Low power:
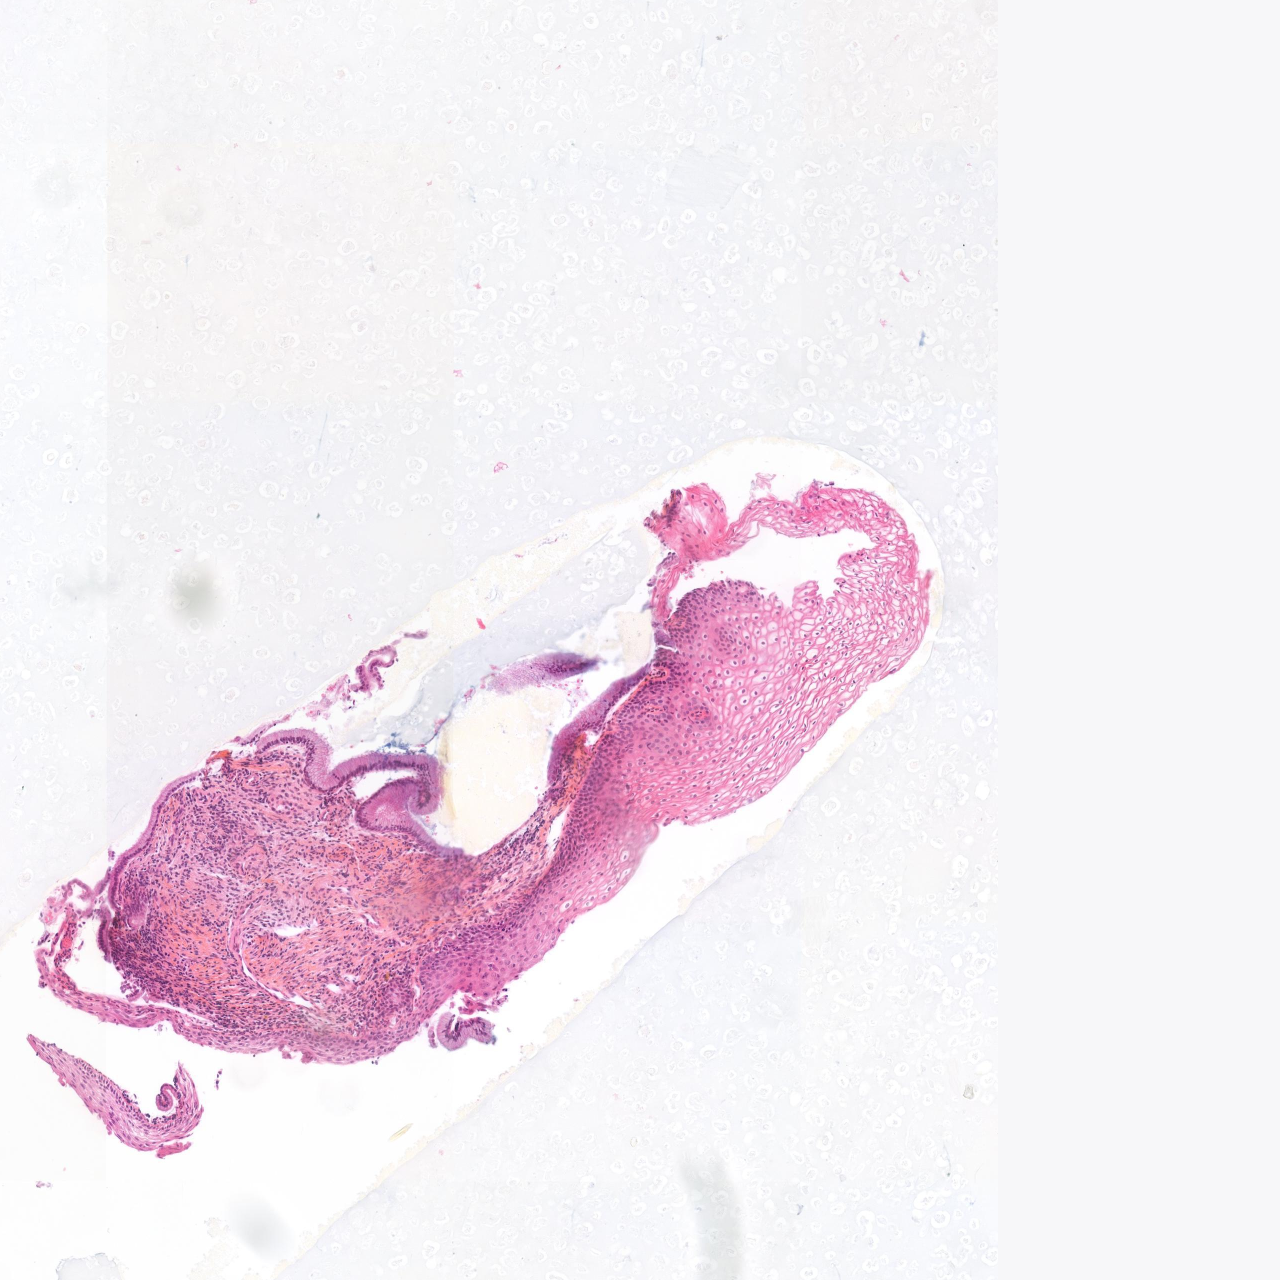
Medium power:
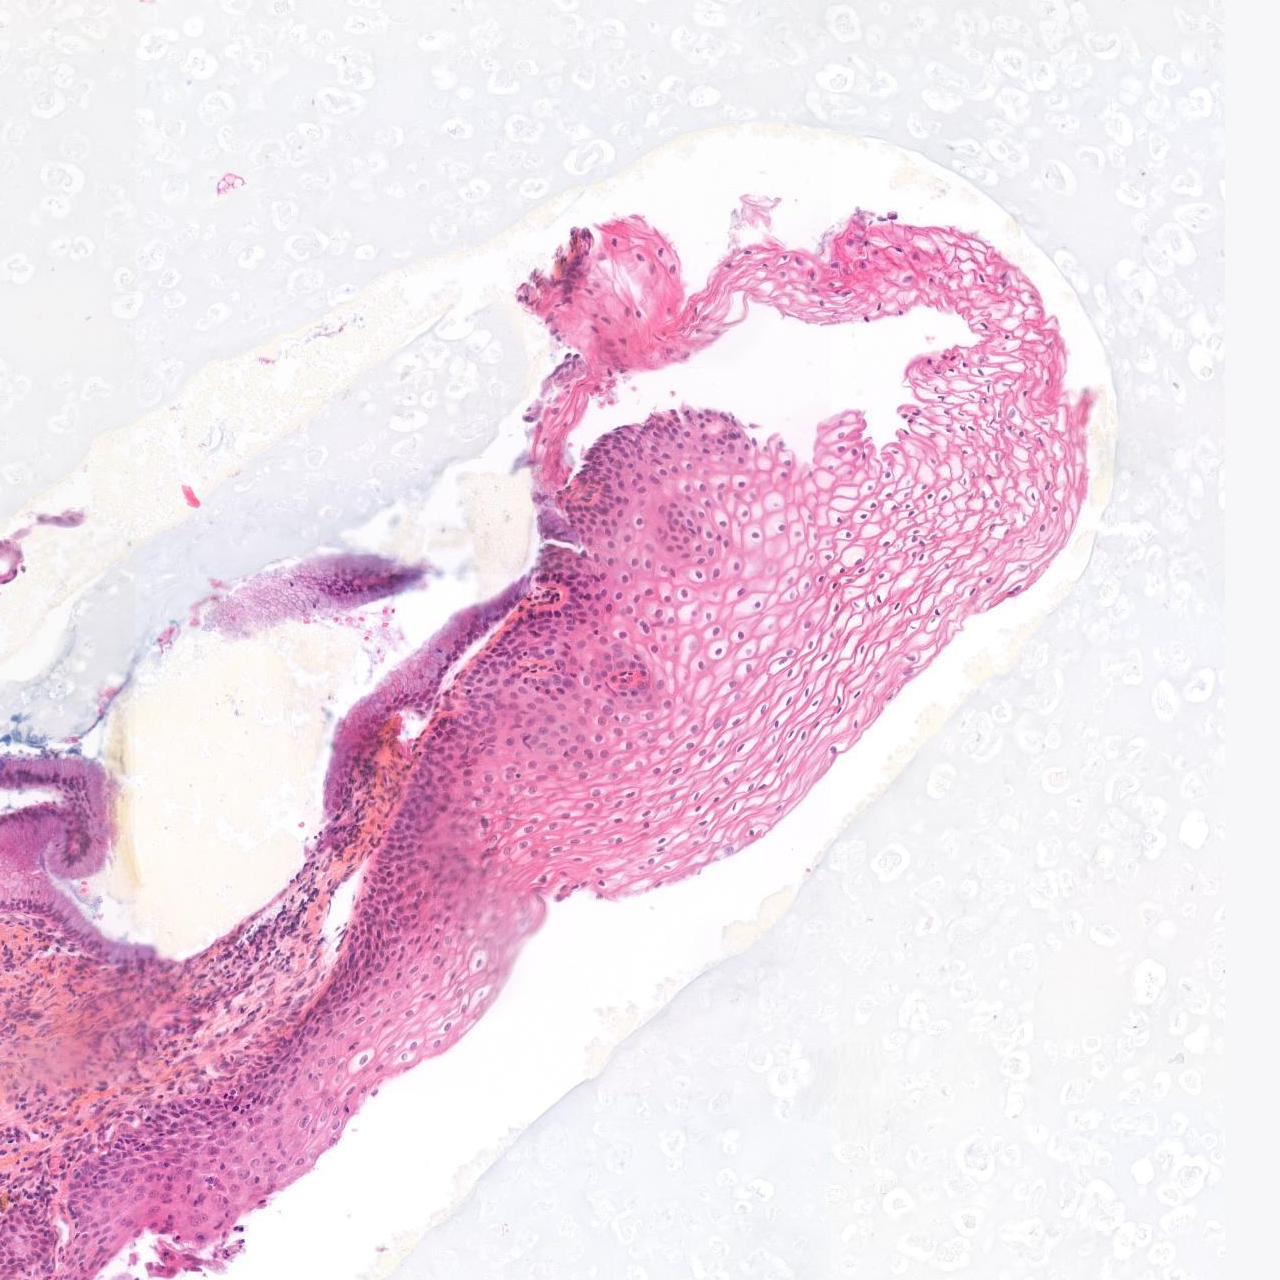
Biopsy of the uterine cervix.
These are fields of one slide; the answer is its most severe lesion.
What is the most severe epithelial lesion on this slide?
Most severe finding on the slide: benign.